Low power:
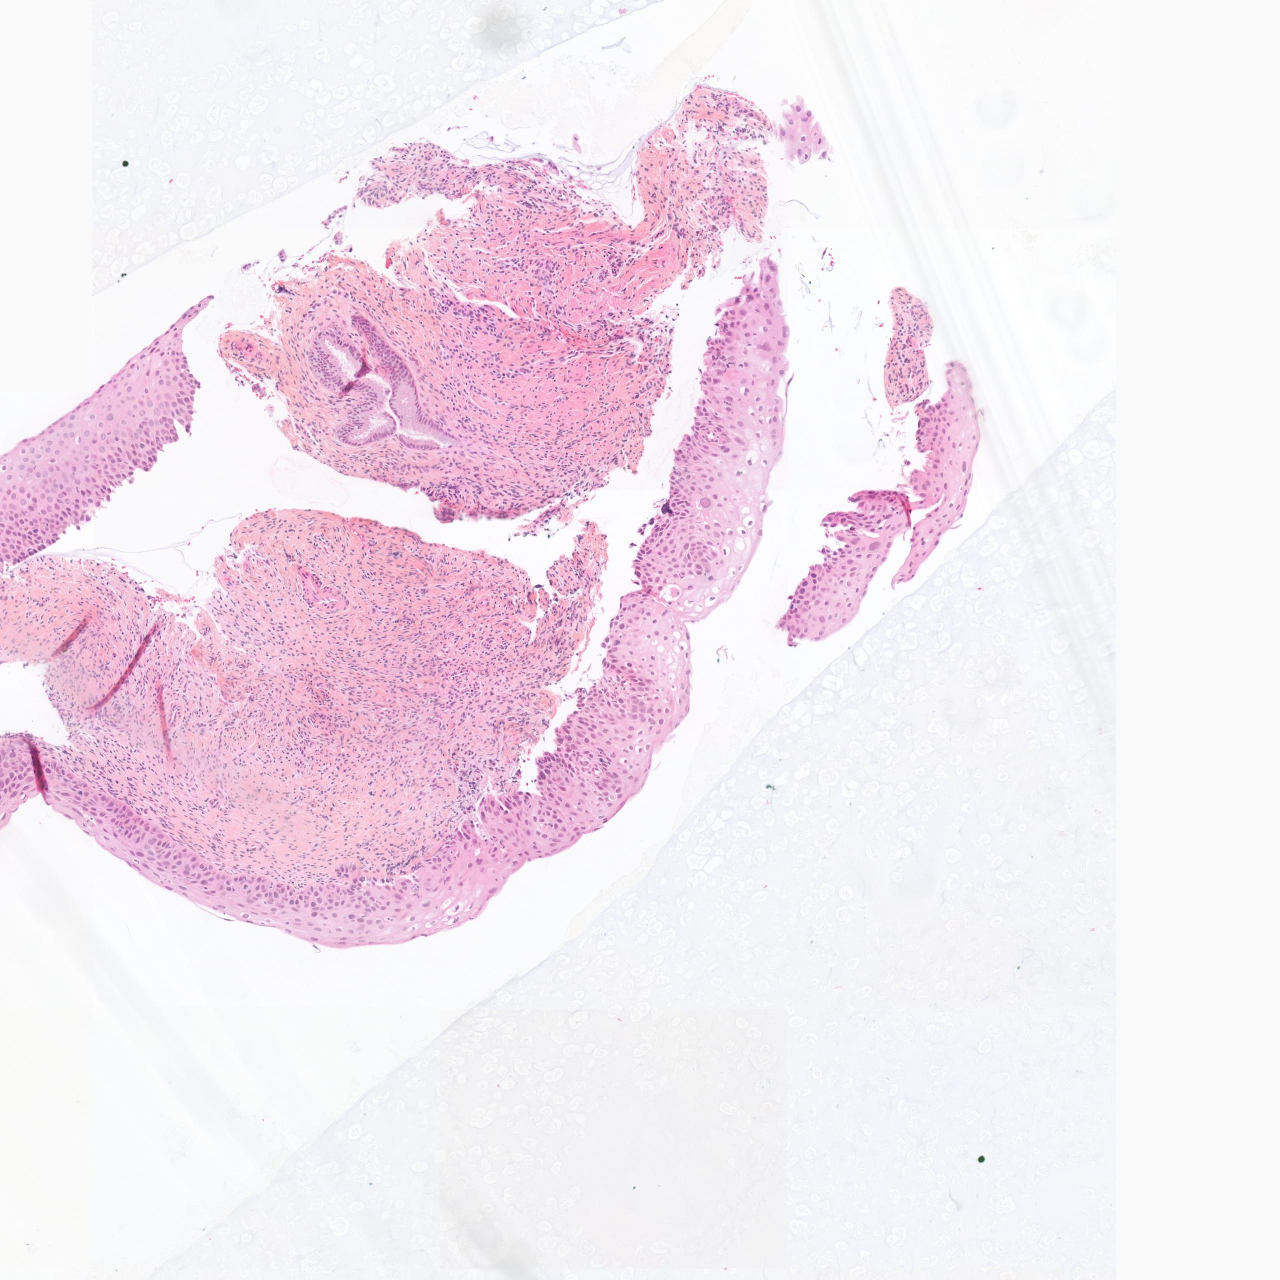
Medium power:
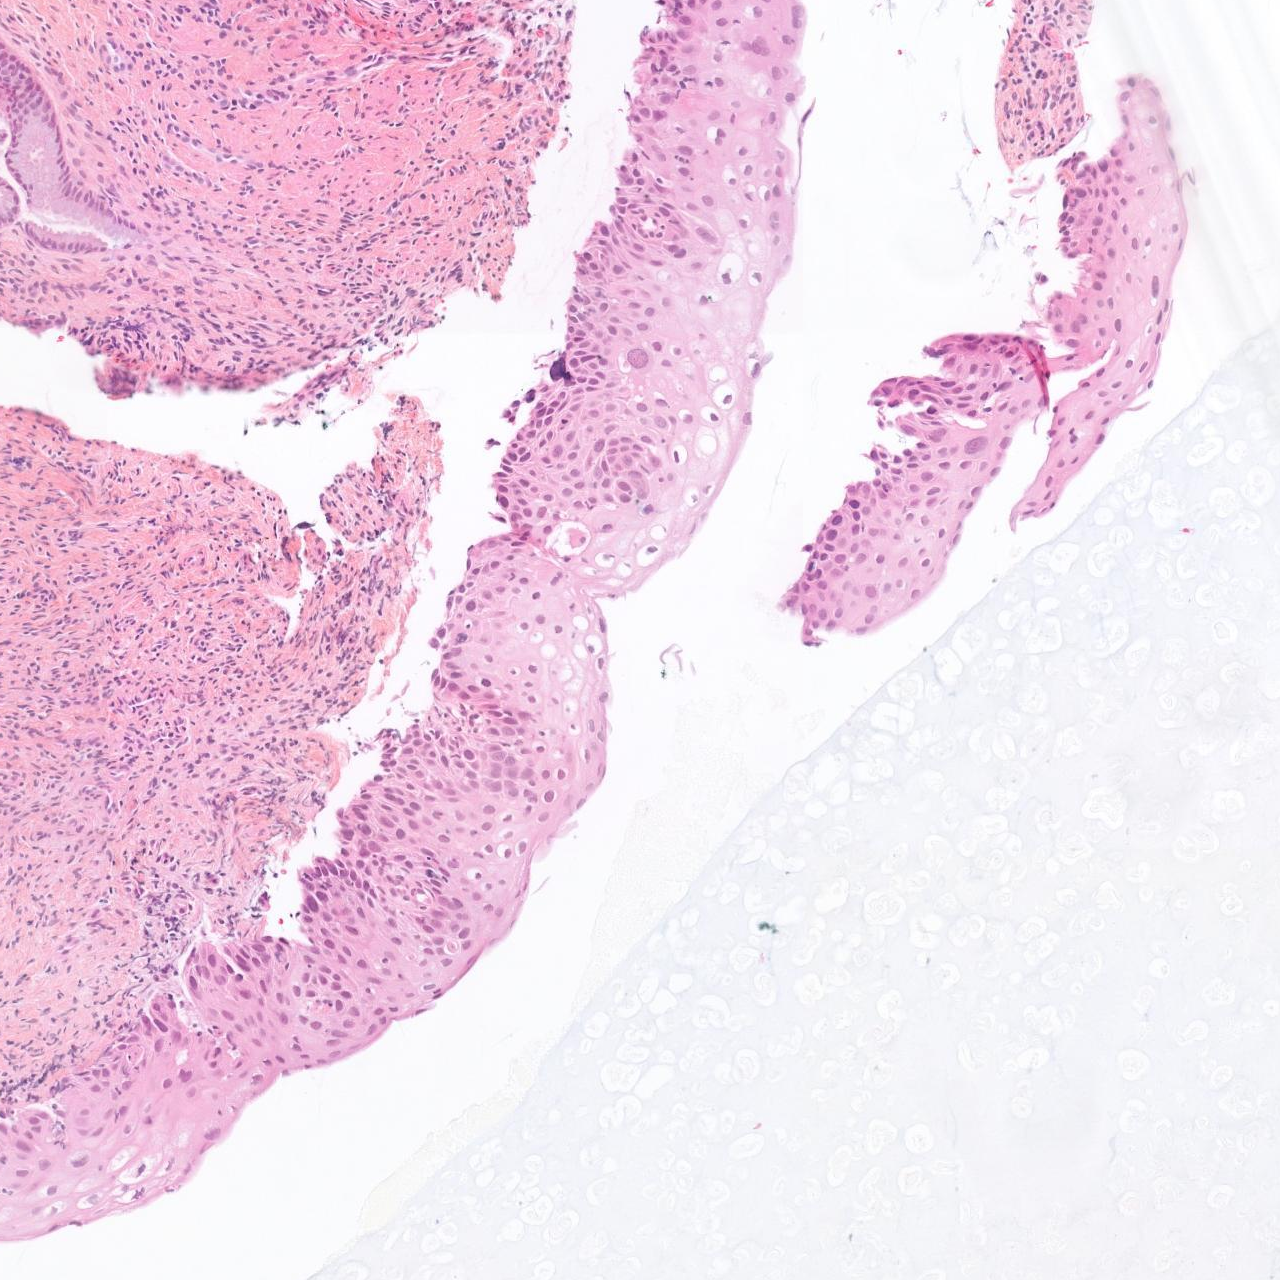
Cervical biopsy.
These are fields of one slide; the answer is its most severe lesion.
LSIL (low-grade squamous intraepithelial lesion).